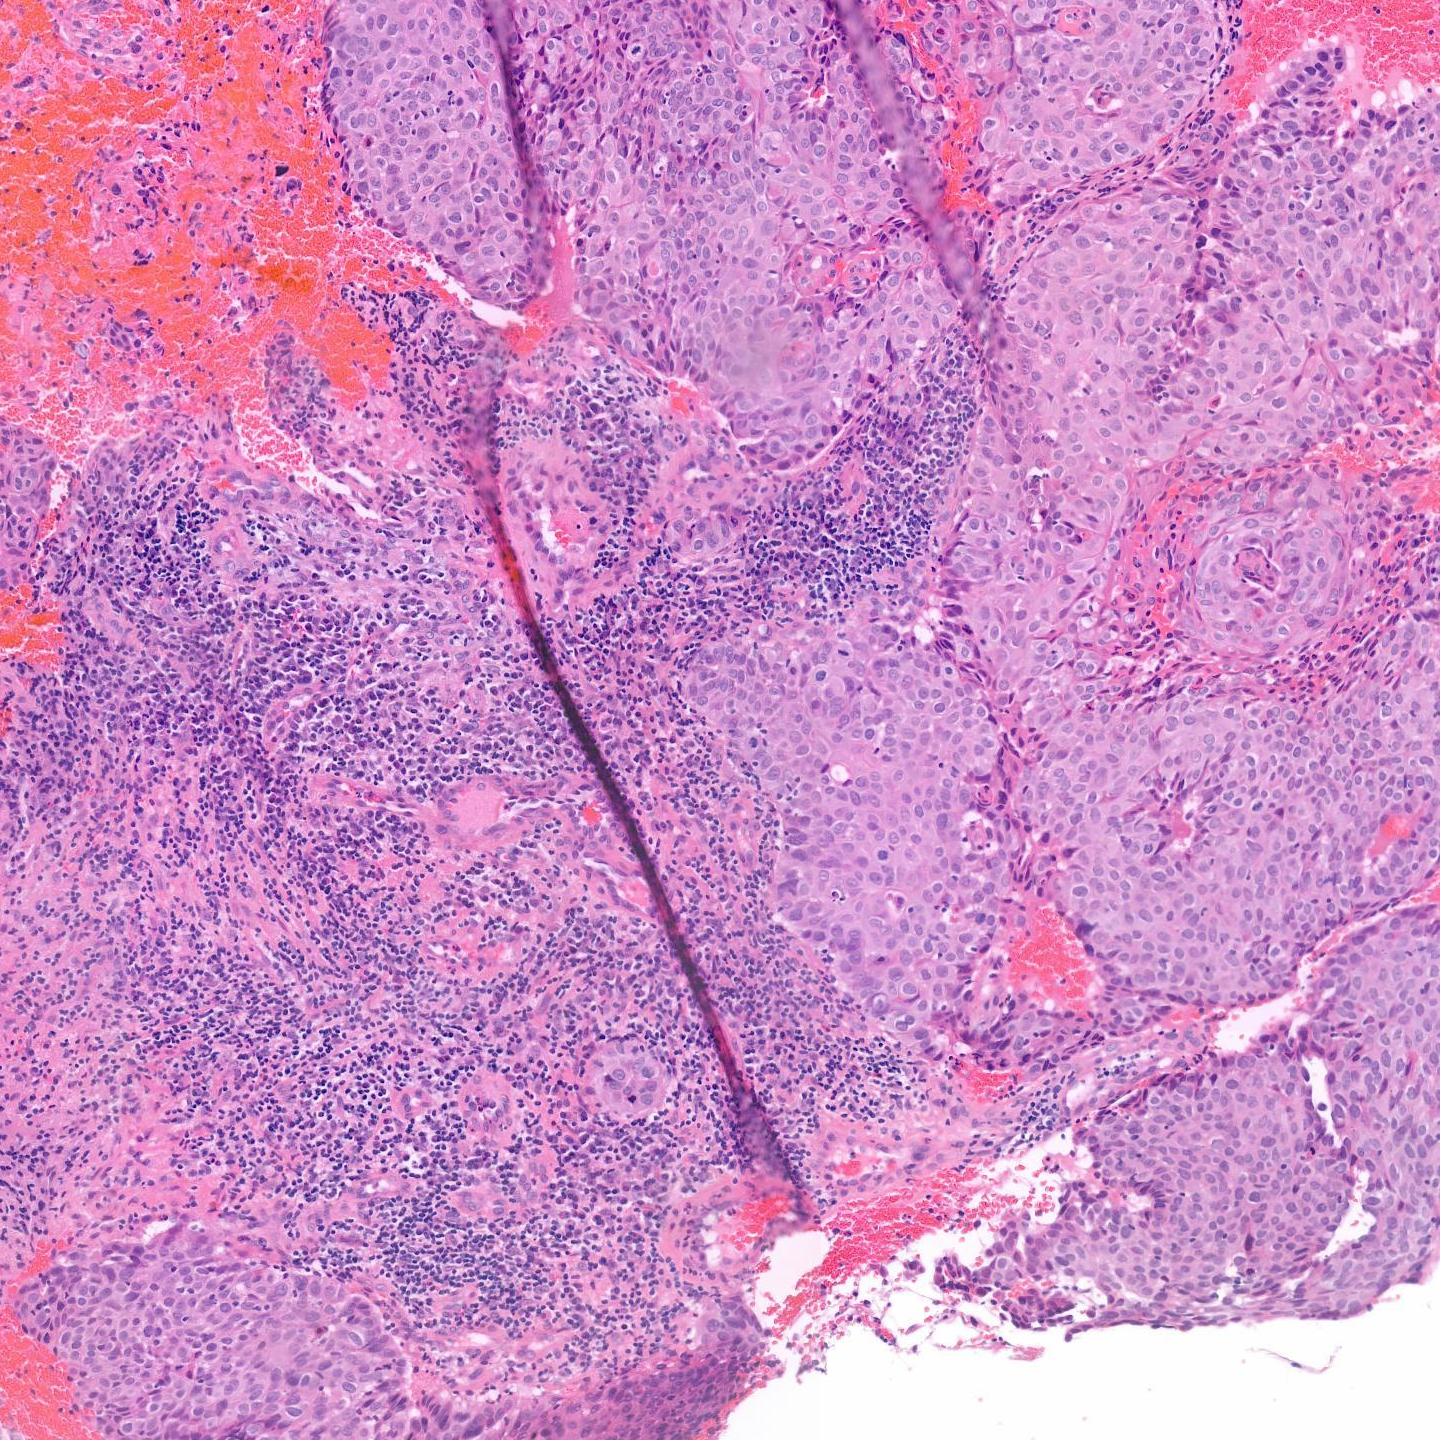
Biopsy of the uterine cervix.
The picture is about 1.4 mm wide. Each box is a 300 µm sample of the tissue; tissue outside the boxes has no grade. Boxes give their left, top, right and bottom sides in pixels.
Invasive squamous carcinoma: left=591, top=382, right=900, bottom=691; left=437, top=954, right=746, bottom=1263